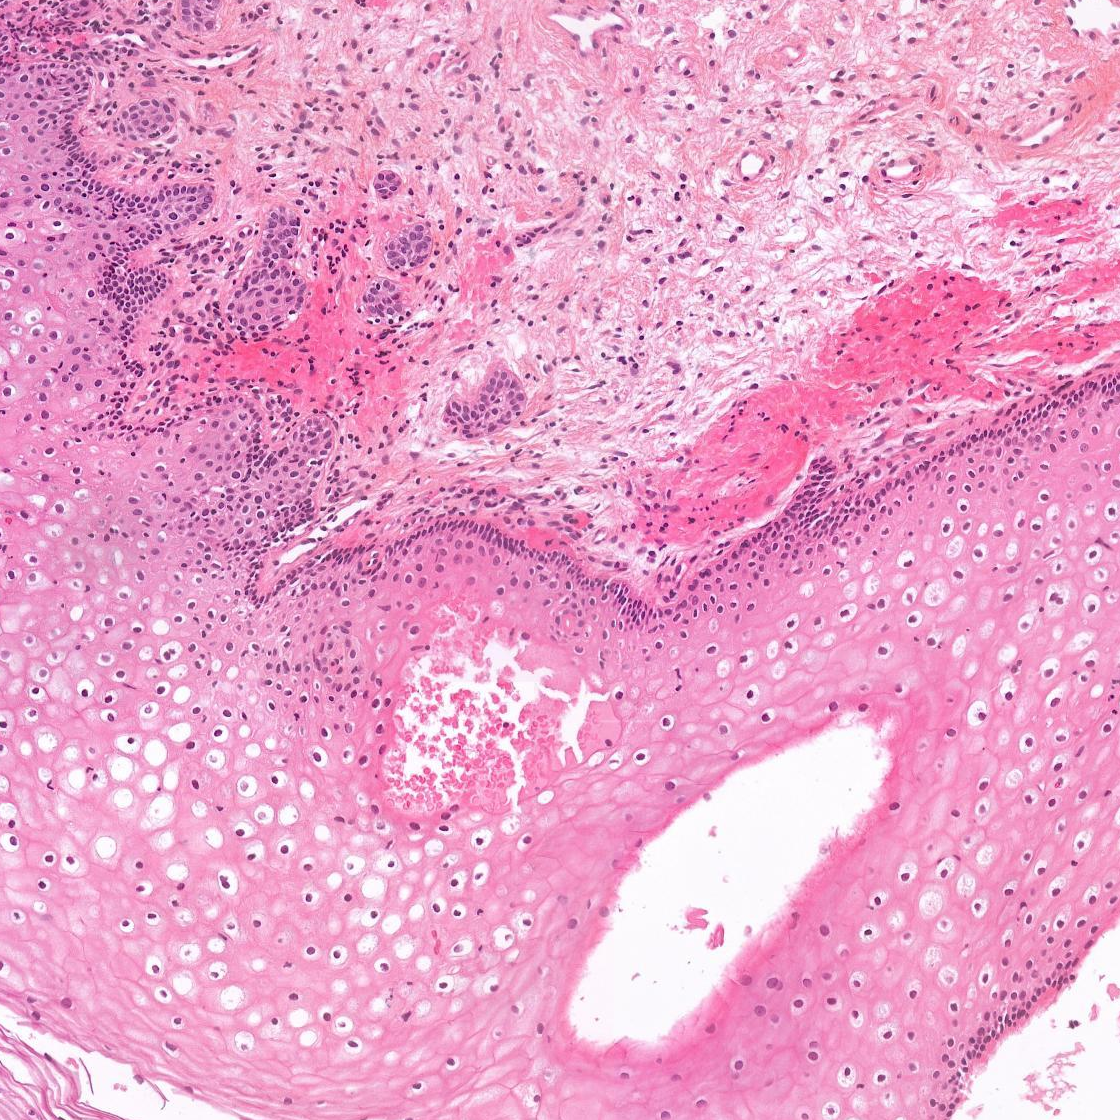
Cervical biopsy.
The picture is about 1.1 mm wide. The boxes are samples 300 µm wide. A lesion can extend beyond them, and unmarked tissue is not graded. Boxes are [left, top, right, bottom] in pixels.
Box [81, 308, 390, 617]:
Benign (normal or subnormal).
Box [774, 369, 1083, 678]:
Benign (normal or subnormal).